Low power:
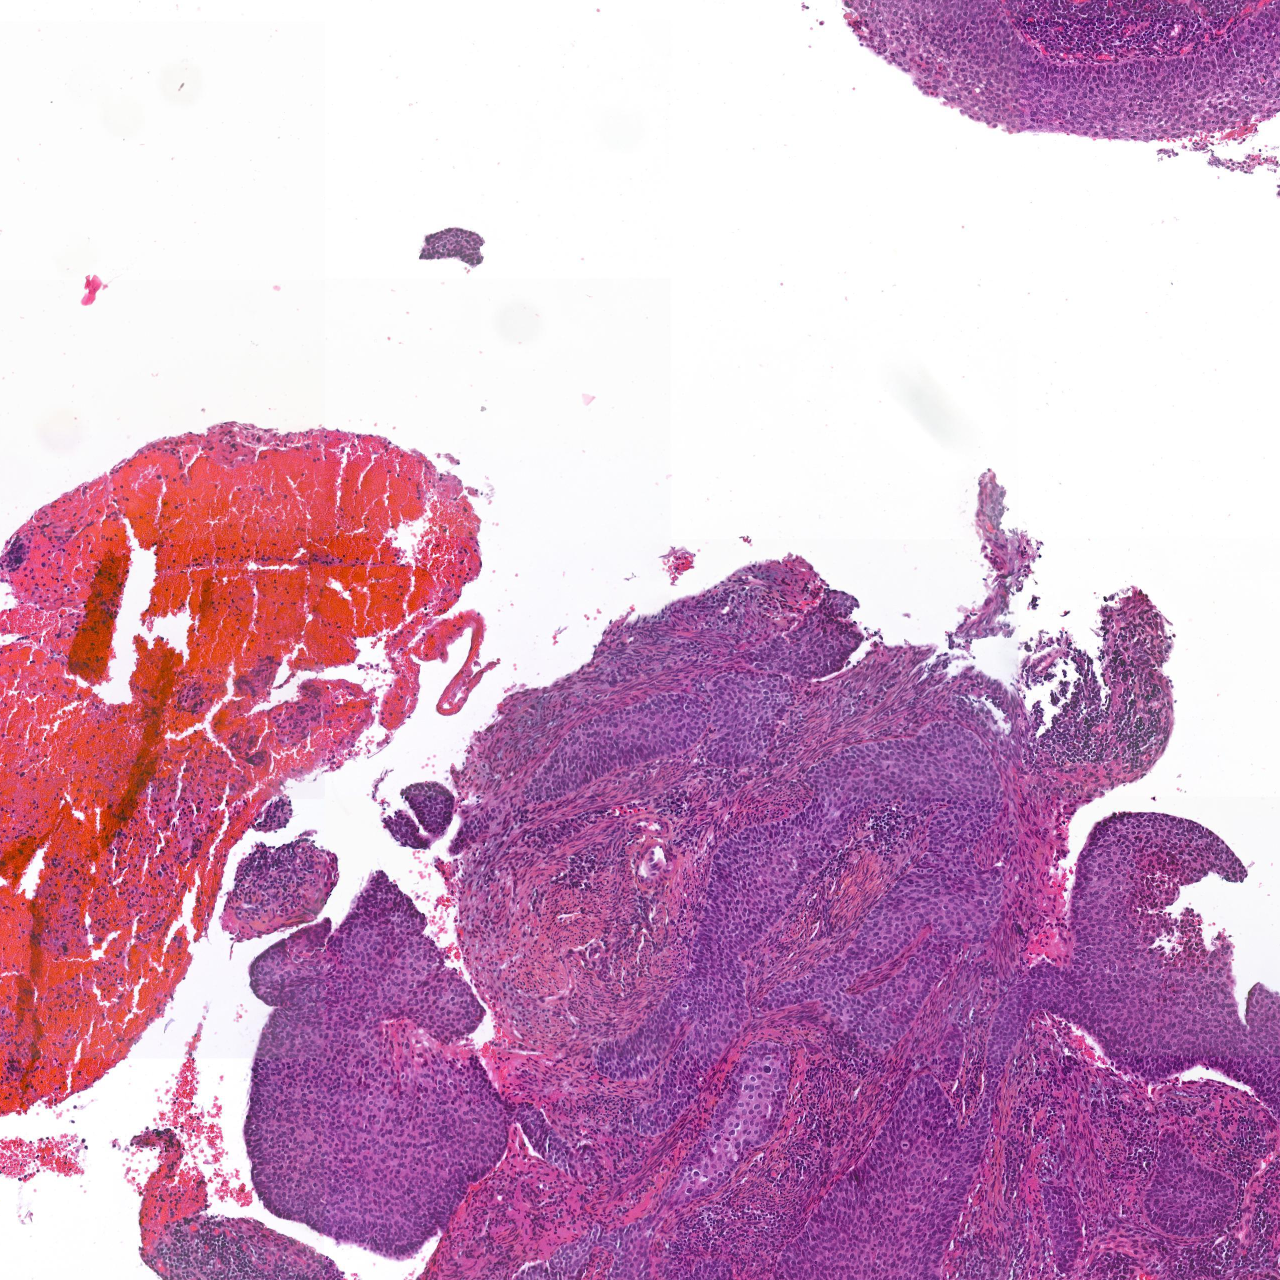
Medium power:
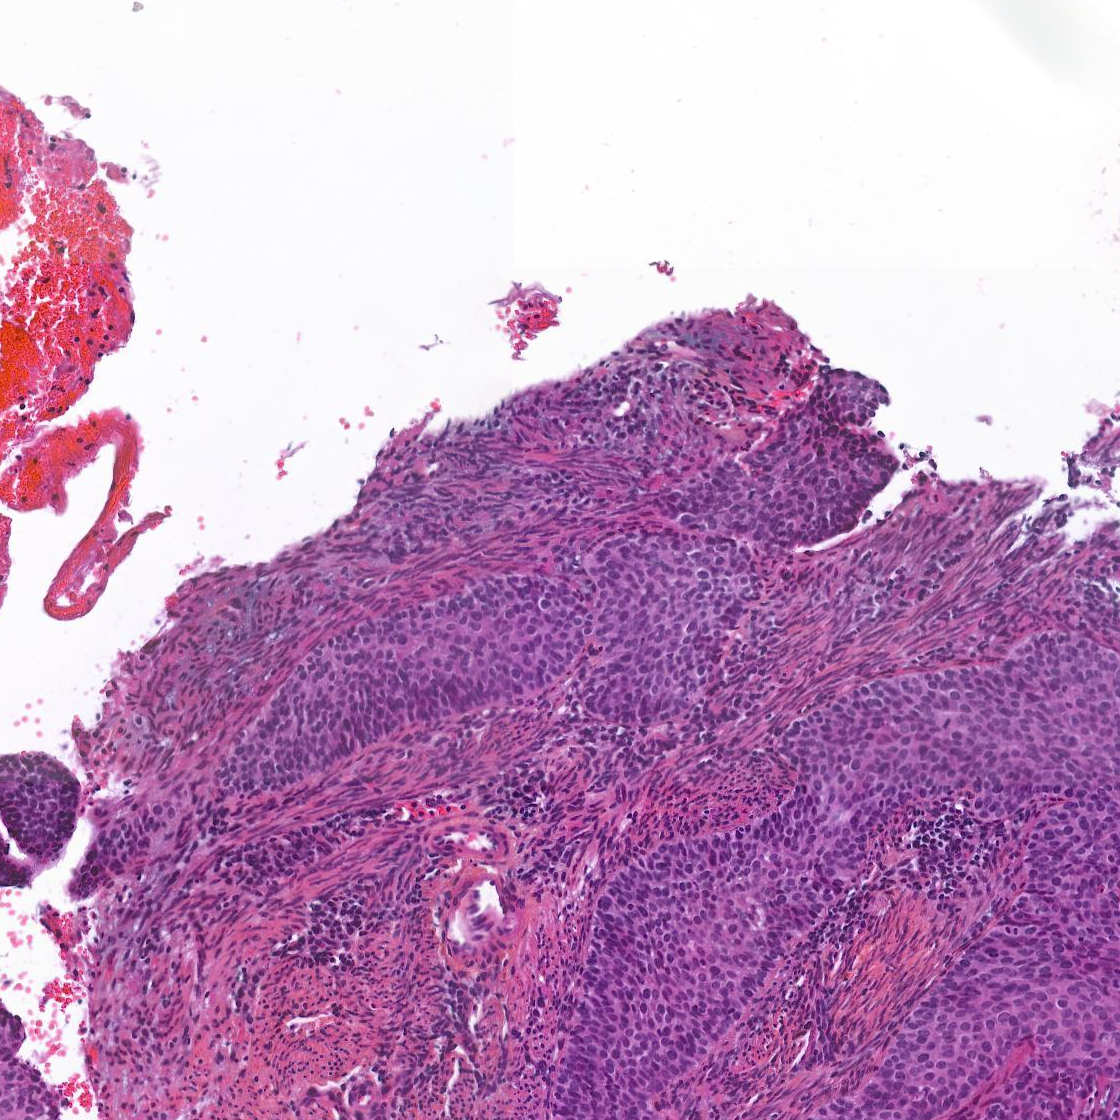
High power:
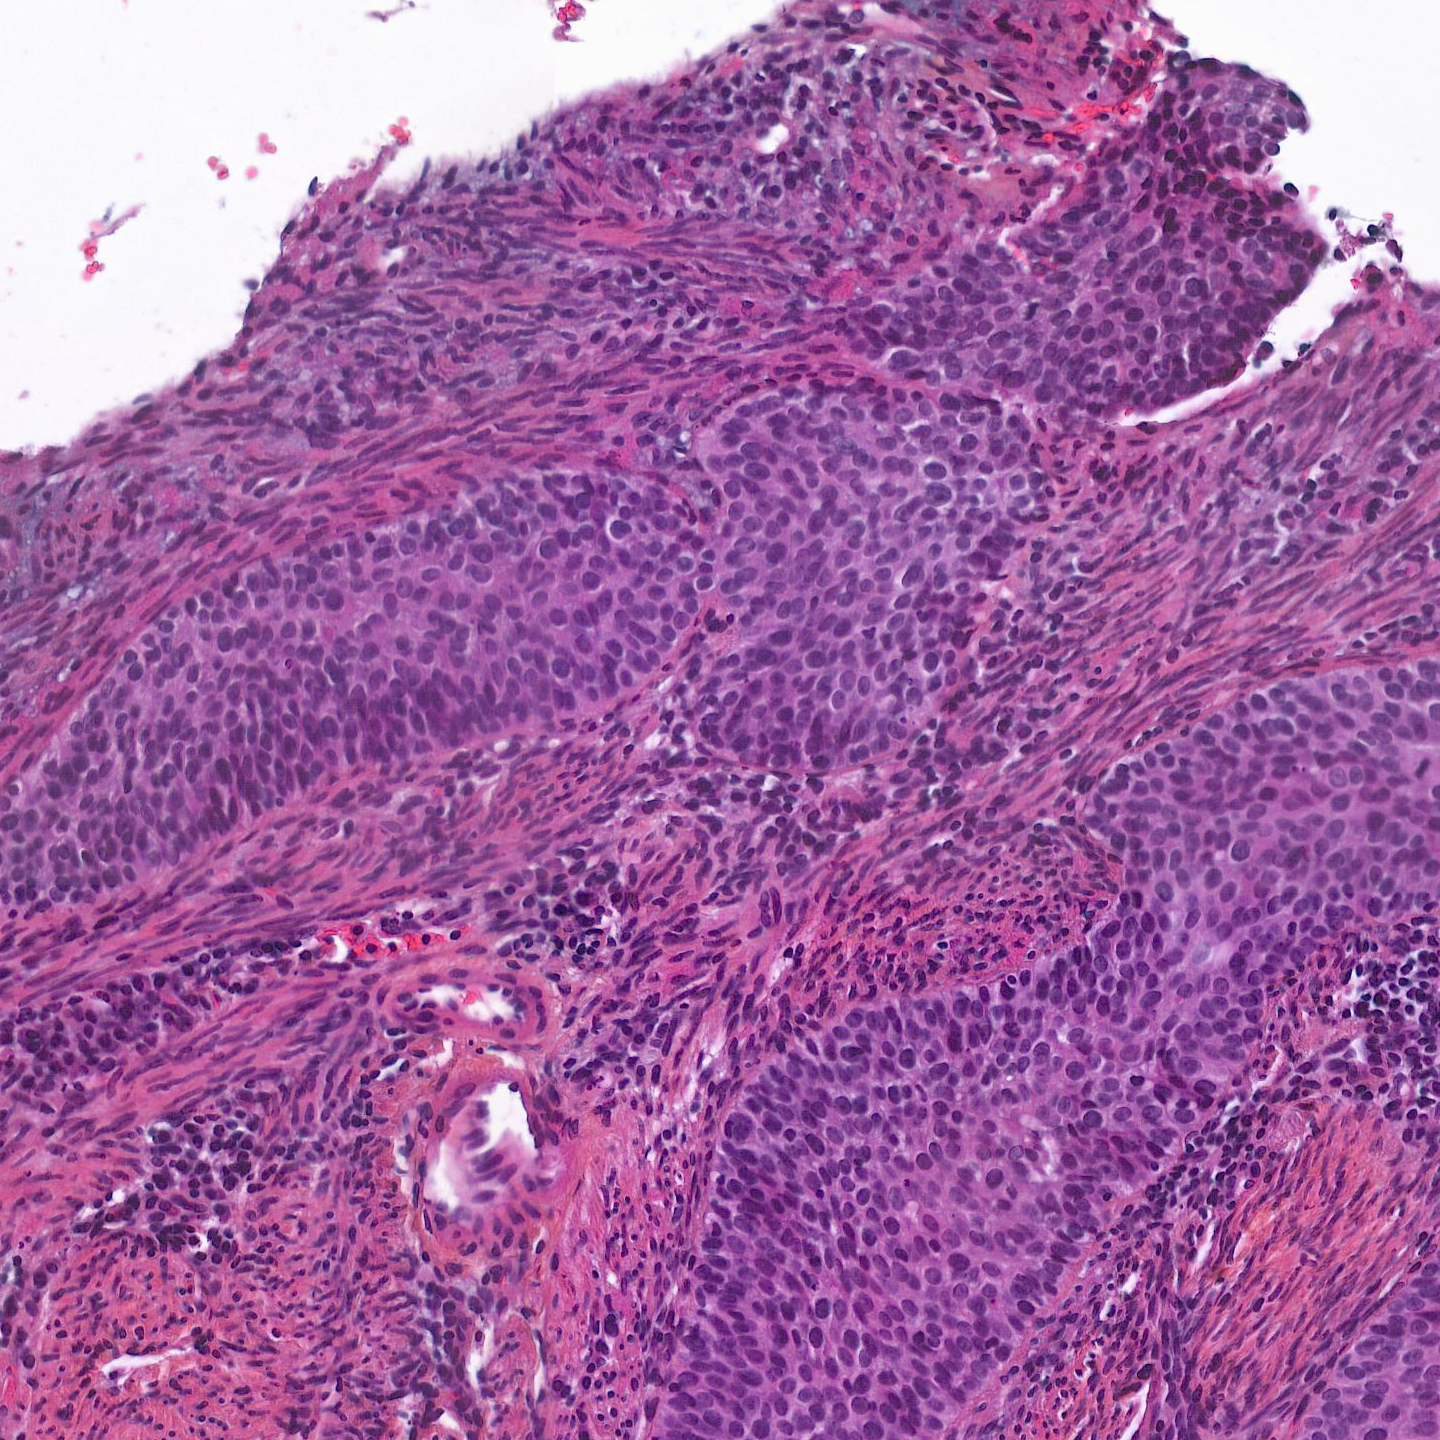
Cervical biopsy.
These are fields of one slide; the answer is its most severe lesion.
Most severe finding on the slide: invasive squamous carcinoma.